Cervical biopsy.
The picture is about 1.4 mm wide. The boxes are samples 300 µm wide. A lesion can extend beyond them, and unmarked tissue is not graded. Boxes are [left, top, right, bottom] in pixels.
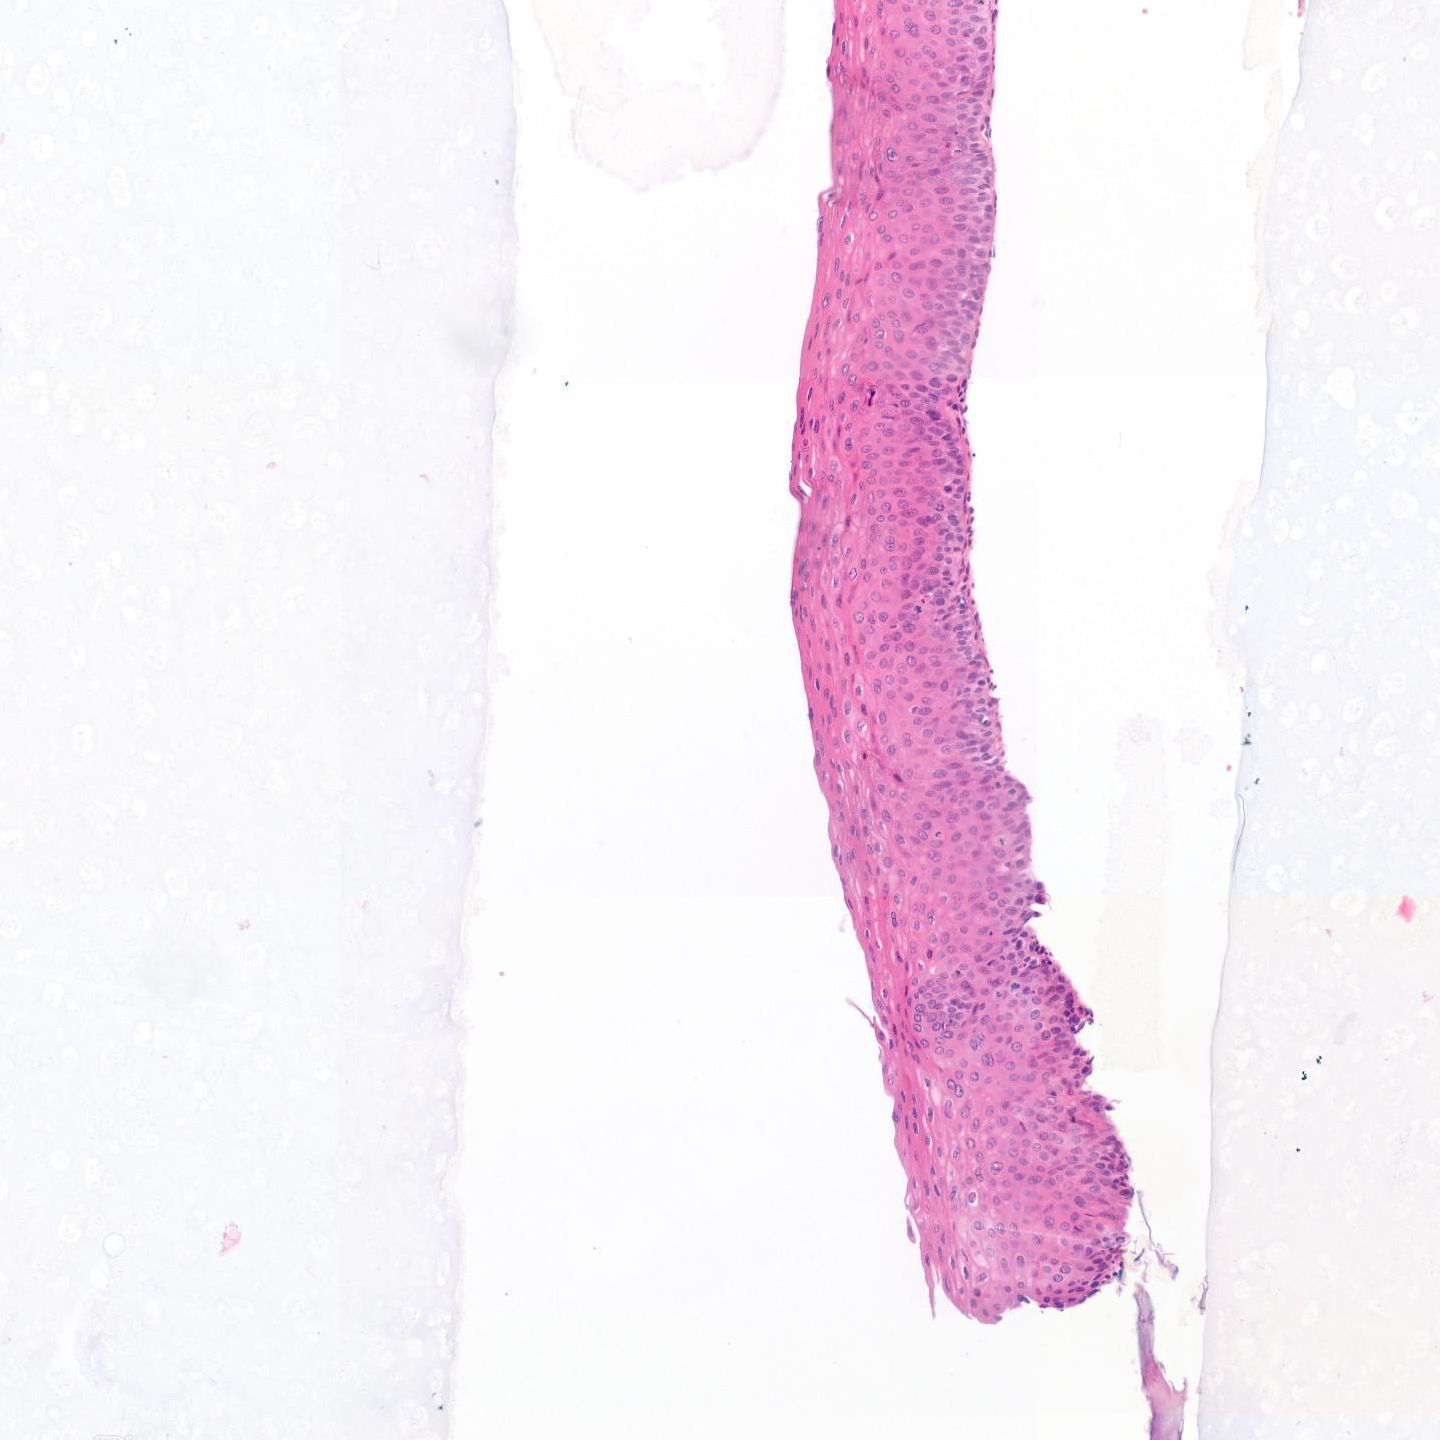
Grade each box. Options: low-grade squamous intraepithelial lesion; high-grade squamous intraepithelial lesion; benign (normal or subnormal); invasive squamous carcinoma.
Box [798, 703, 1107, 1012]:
Low-grade squamous intraepithelial lesion.